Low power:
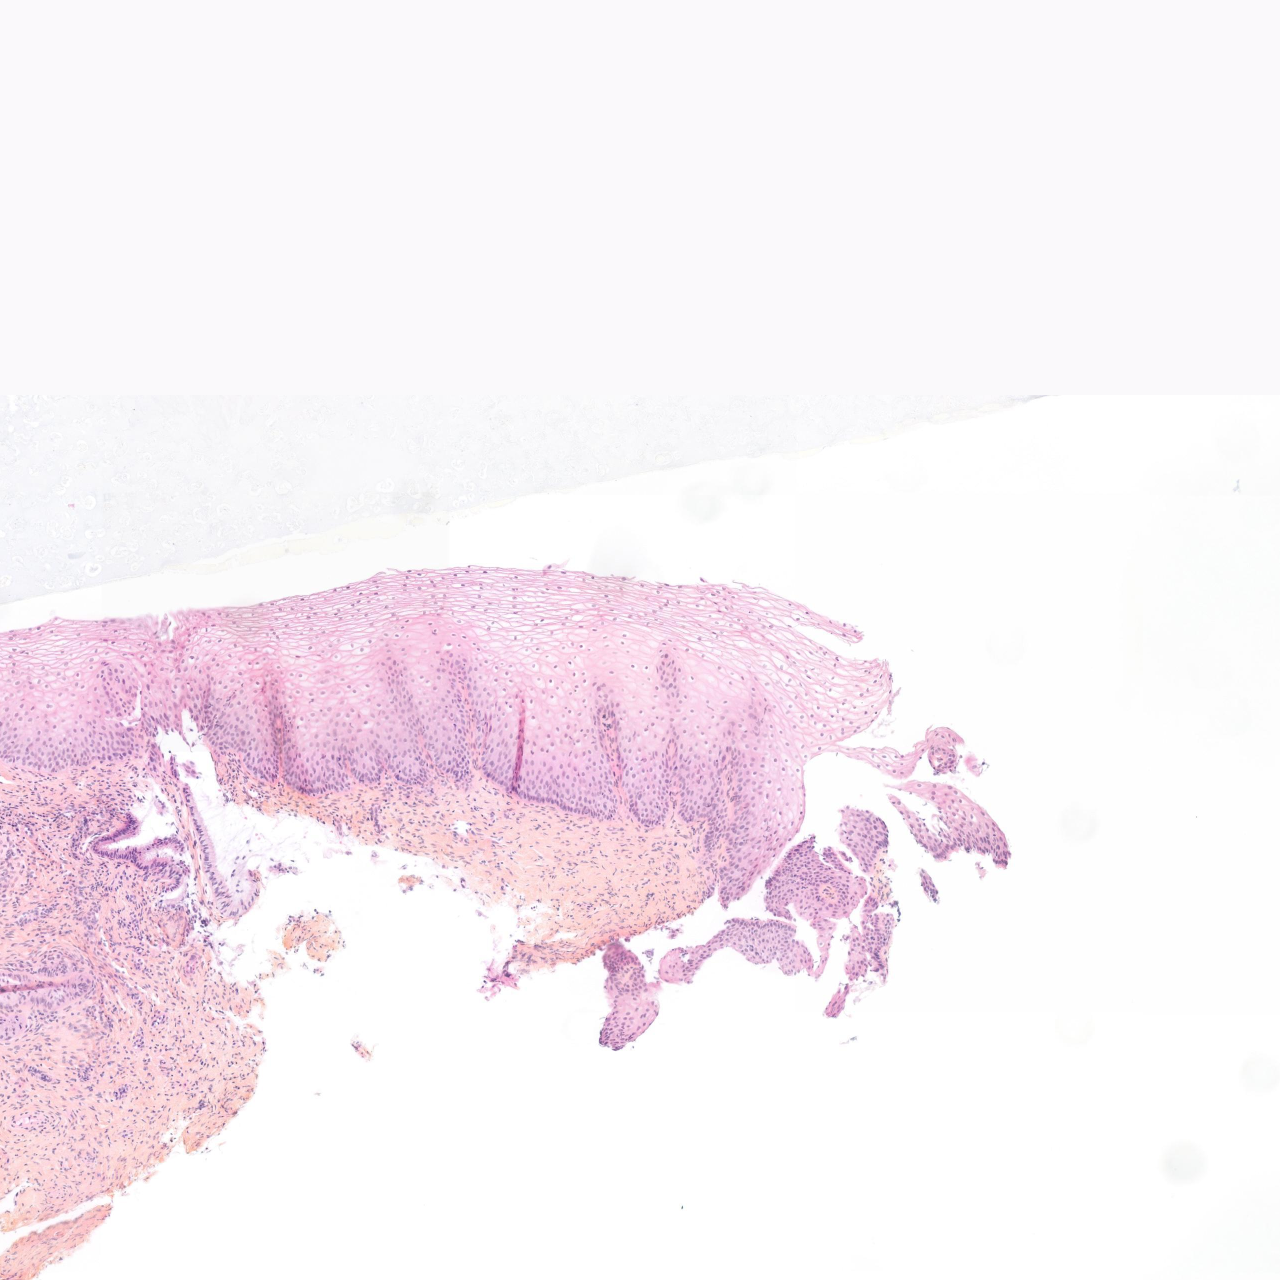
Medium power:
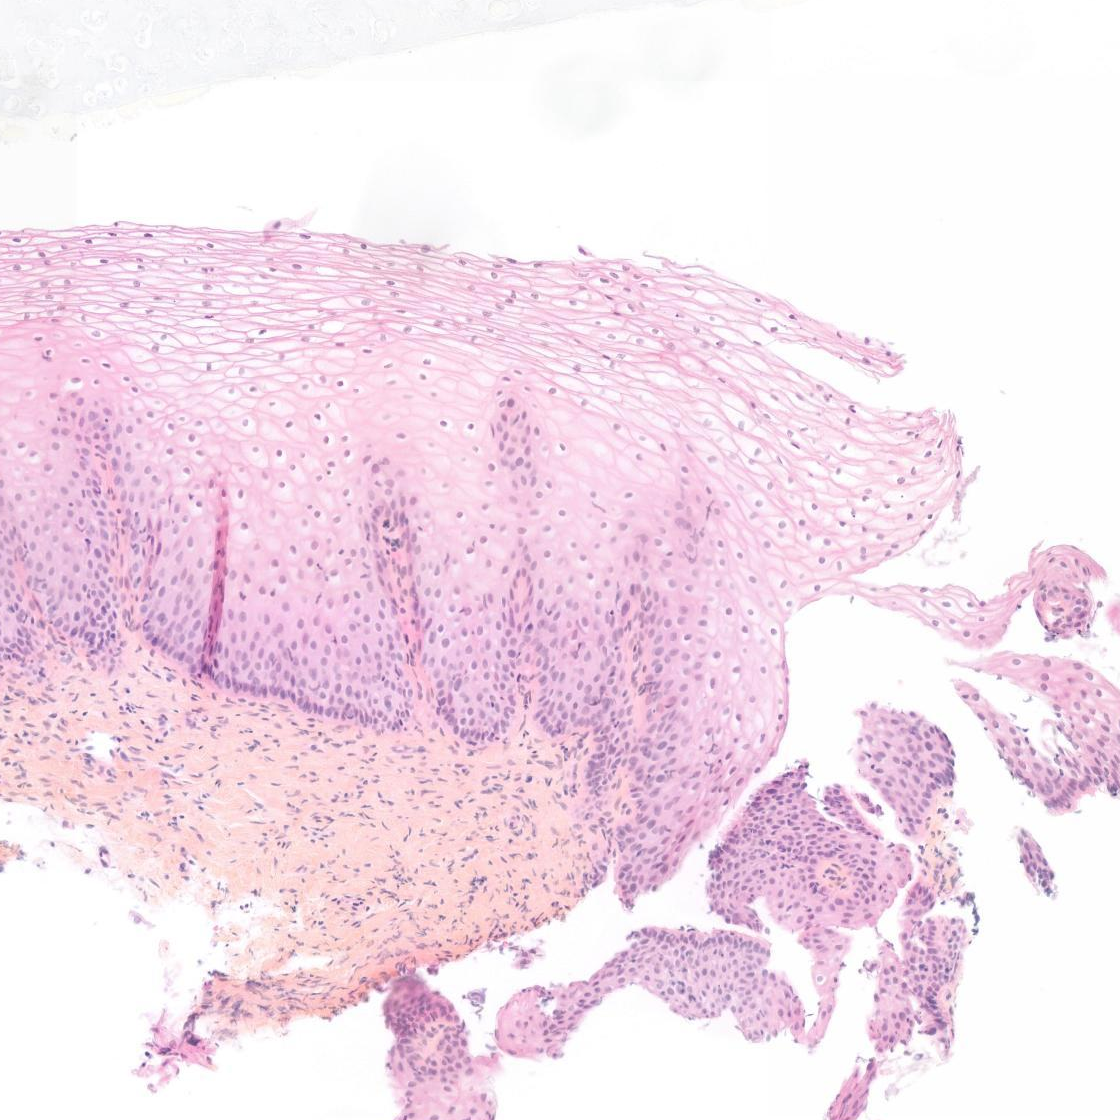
Biopsy of the uterine cervix.
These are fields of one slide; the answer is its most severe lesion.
Most severe finding on the slide: LSIL (low-grade squamous intraepithelial lesion).